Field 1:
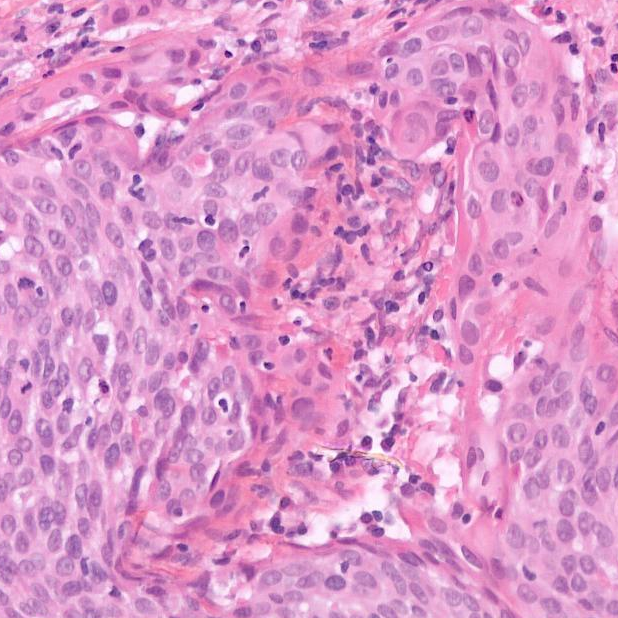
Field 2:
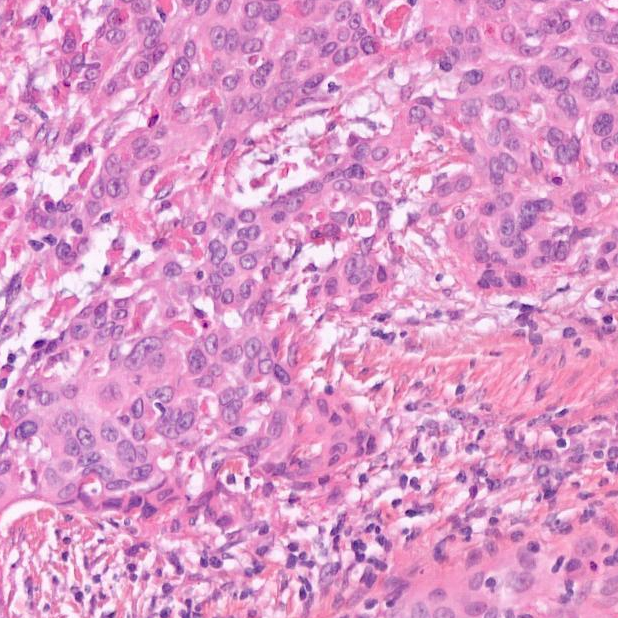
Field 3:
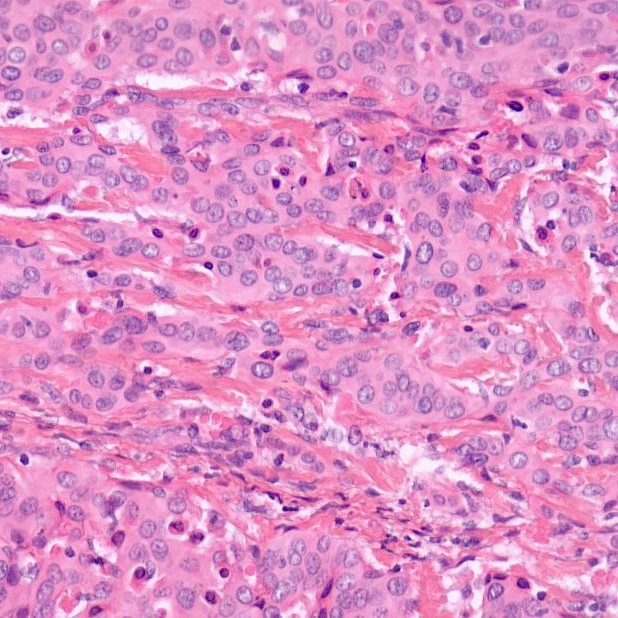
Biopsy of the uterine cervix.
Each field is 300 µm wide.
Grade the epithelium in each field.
Field 1: invasive cancer (squamous carcinoma).
Field 2: invasive cancer (squamous carcinoma).
Field 3: invasive cancer (squamous carcinoma).